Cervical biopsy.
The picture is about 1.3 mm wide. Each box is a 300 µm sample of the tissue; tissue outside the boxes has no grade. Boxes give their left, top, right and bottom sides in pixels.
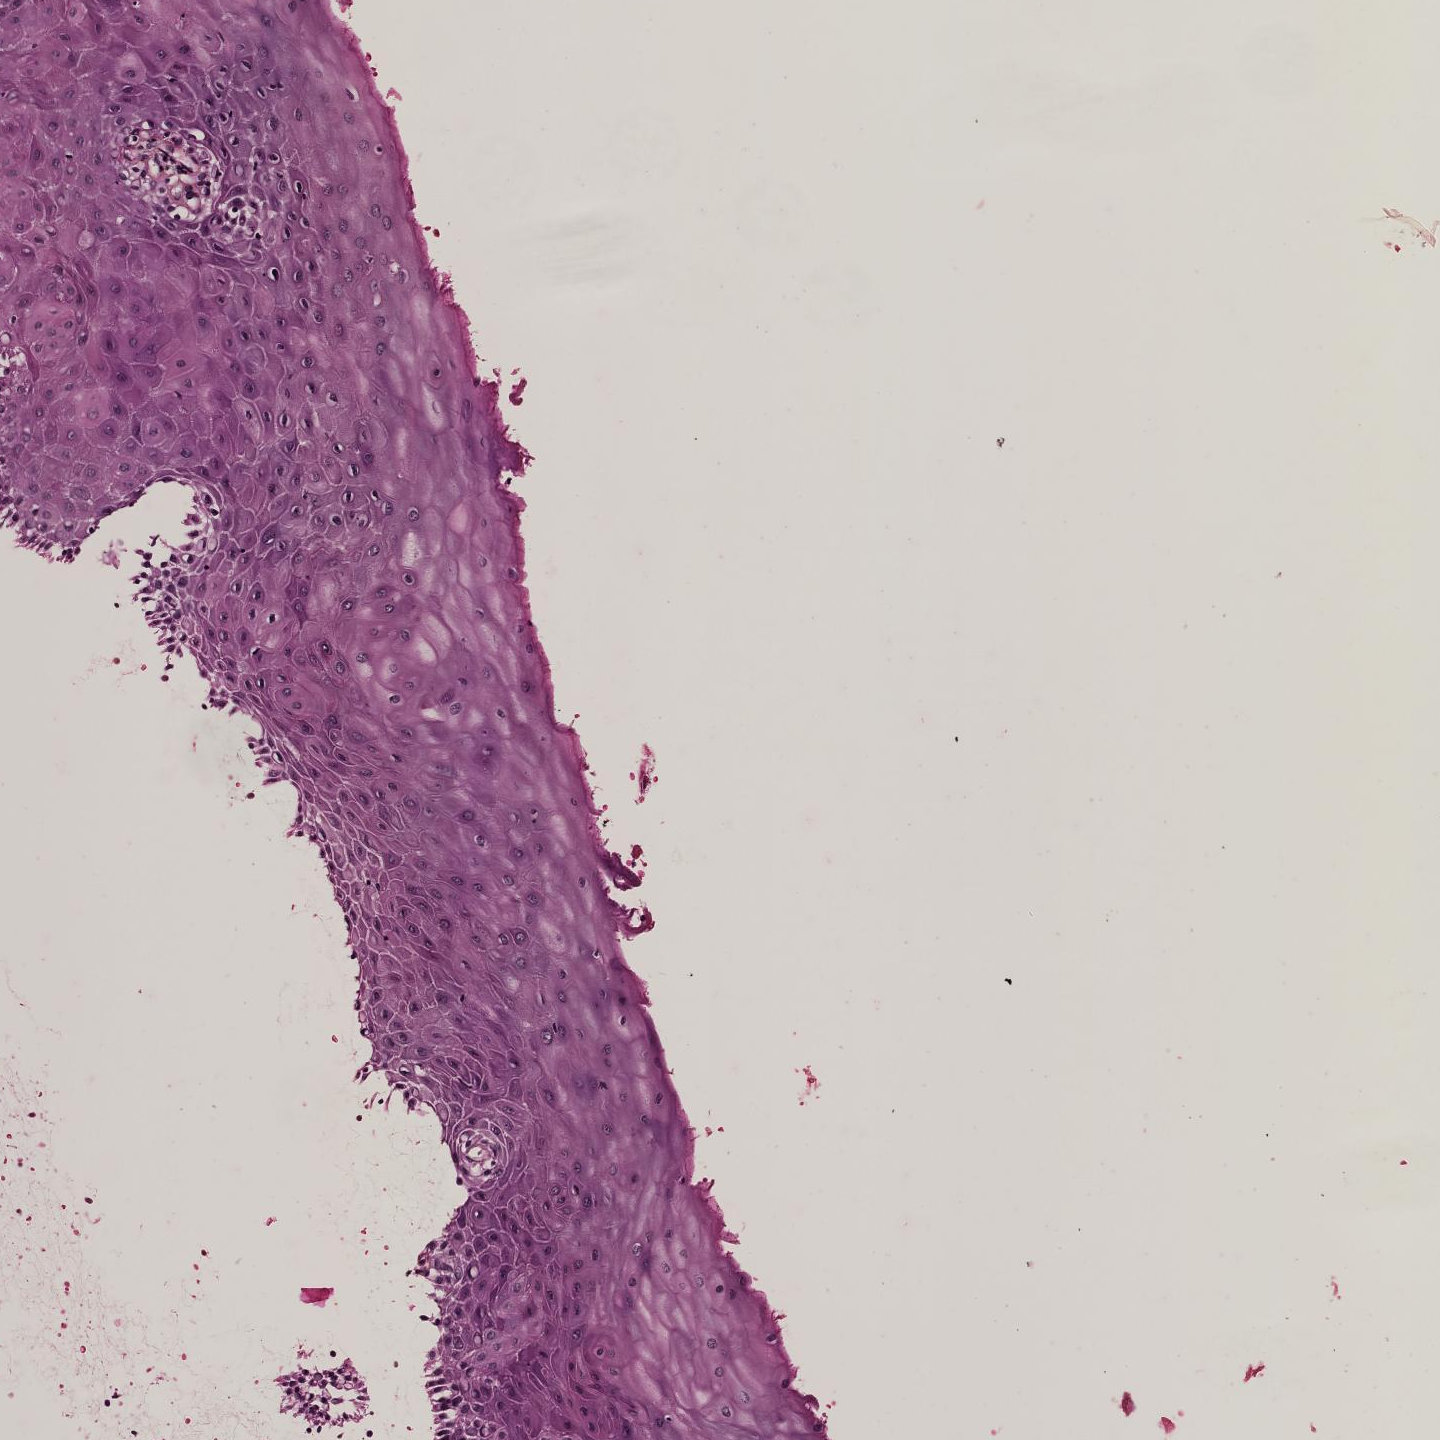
Benign: left=126, top=152, right=458, bottom=484; left=514, top=1064, right=846, bottom=1396